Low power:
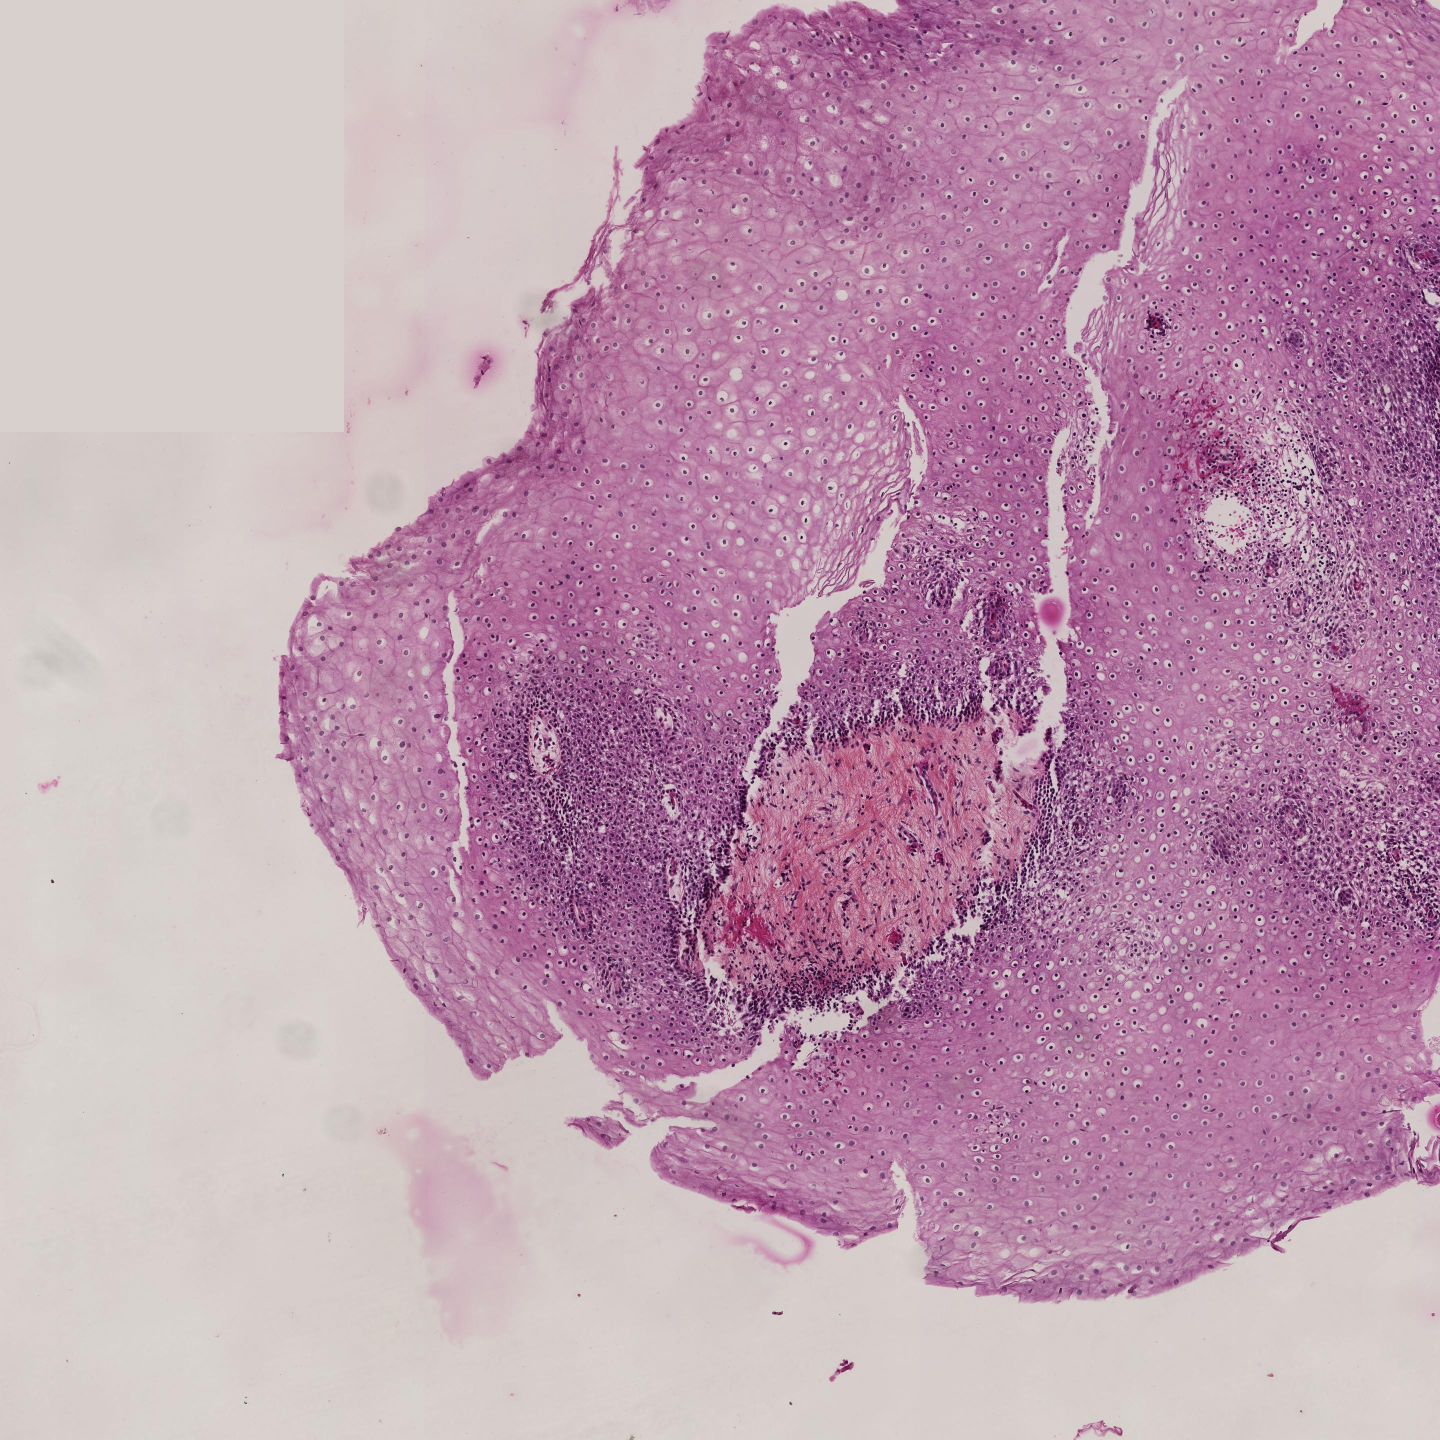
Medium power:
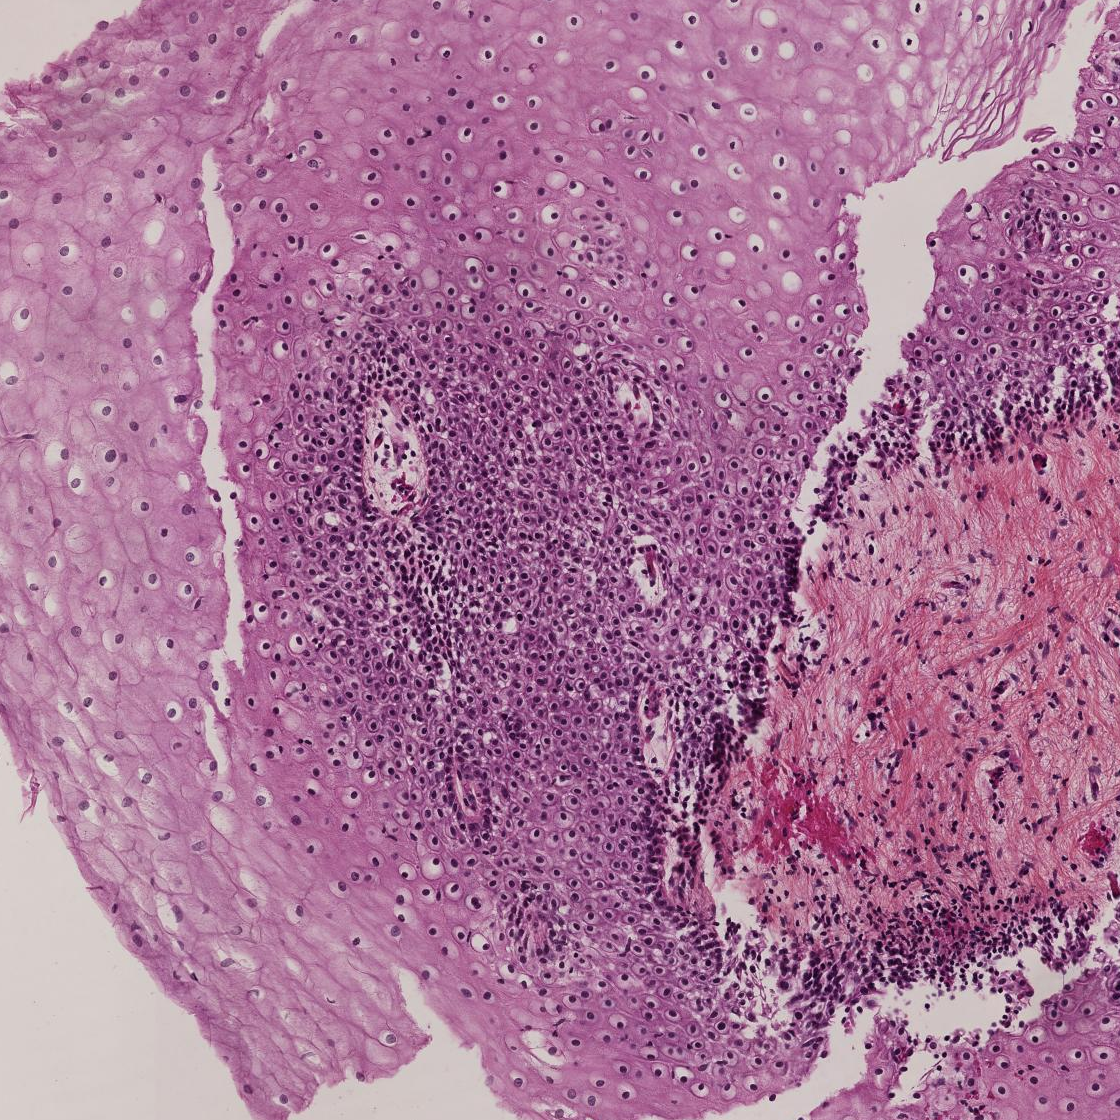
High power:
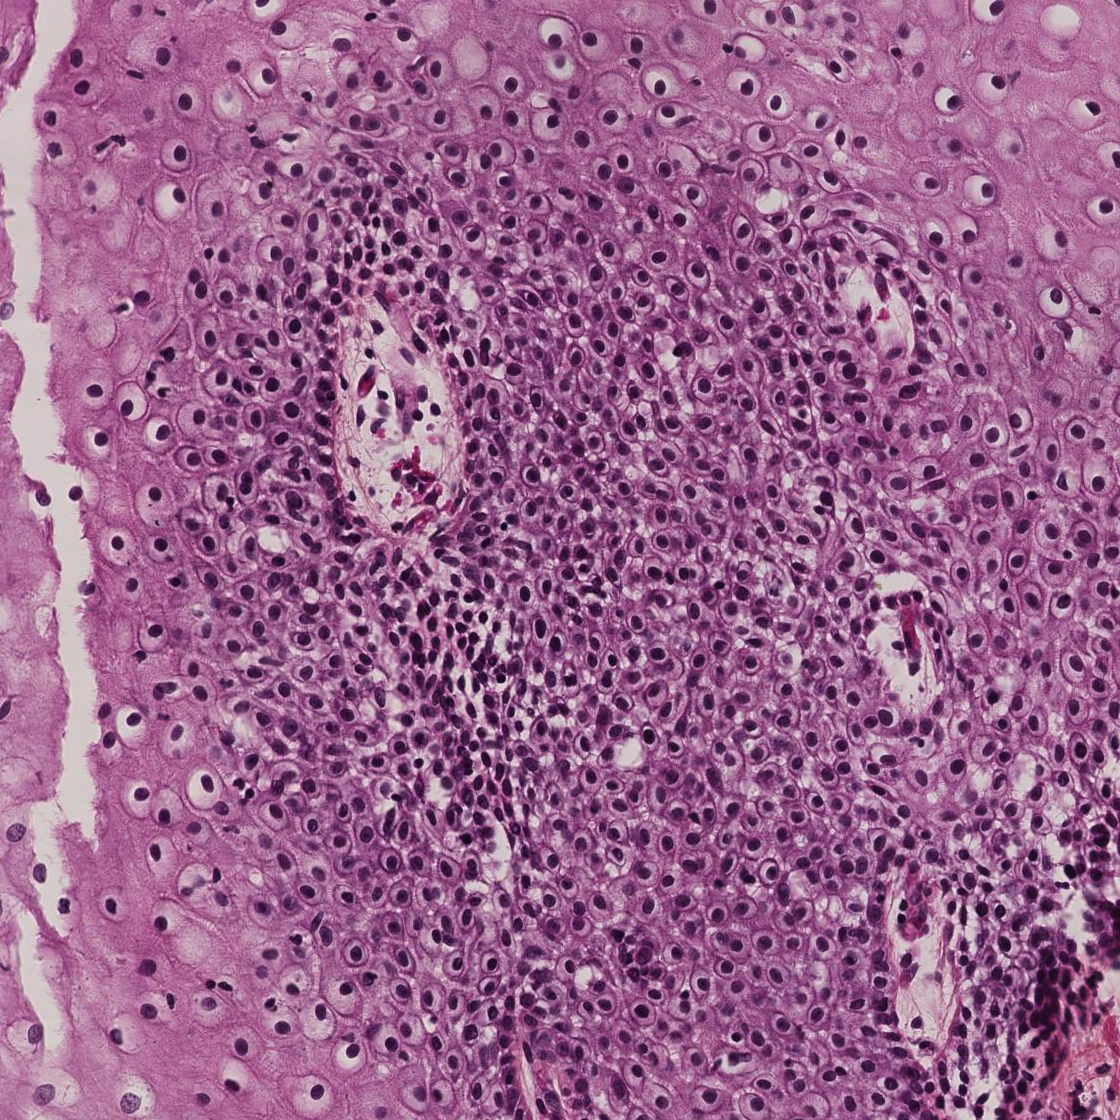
Biopsy of the uterine cervix.
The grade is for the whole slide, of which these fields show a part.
Benign (normal or subnormal).